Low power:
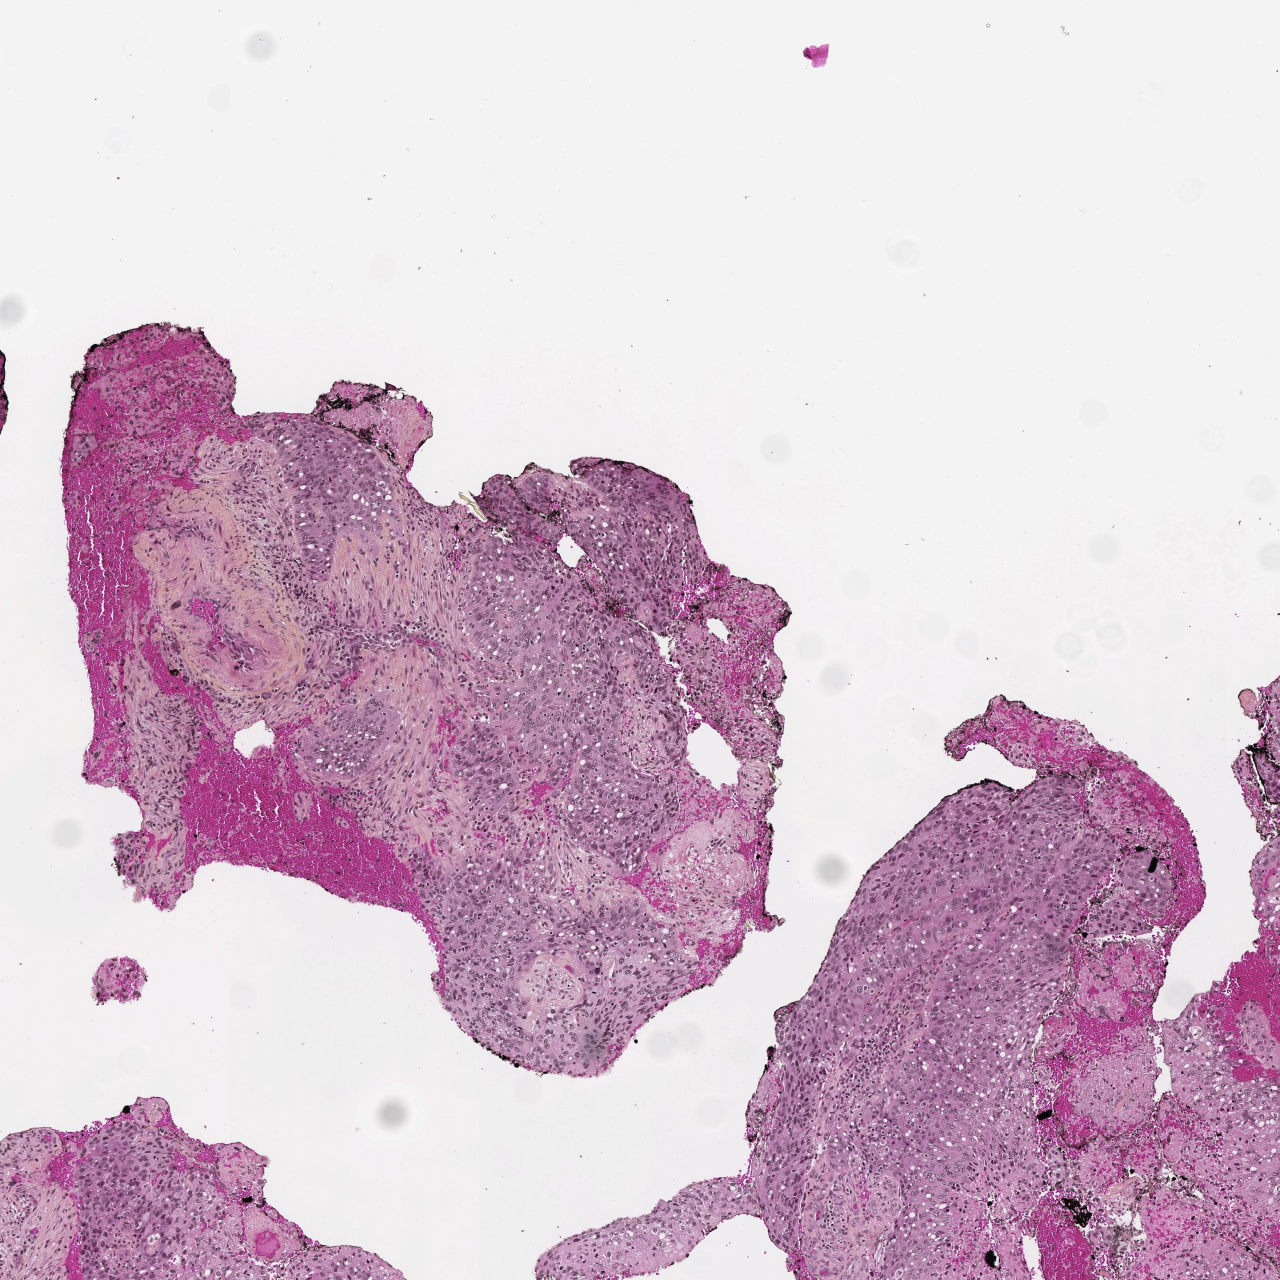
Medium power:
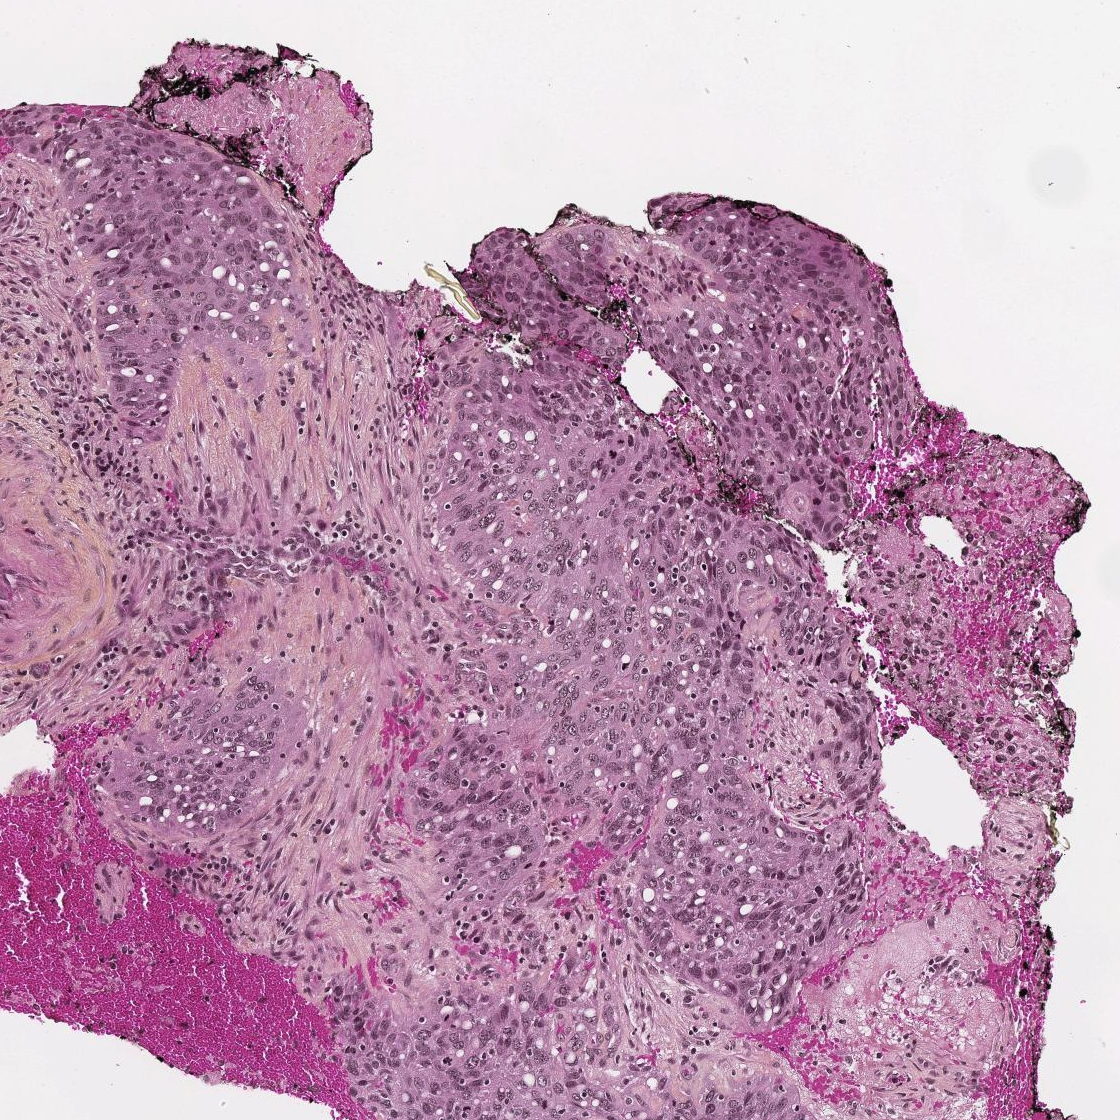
Biopsy of the uterine cervix.
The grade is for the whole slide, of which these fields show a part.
Most severe finding on the slide: invasive cancer (squamous carcinoma).